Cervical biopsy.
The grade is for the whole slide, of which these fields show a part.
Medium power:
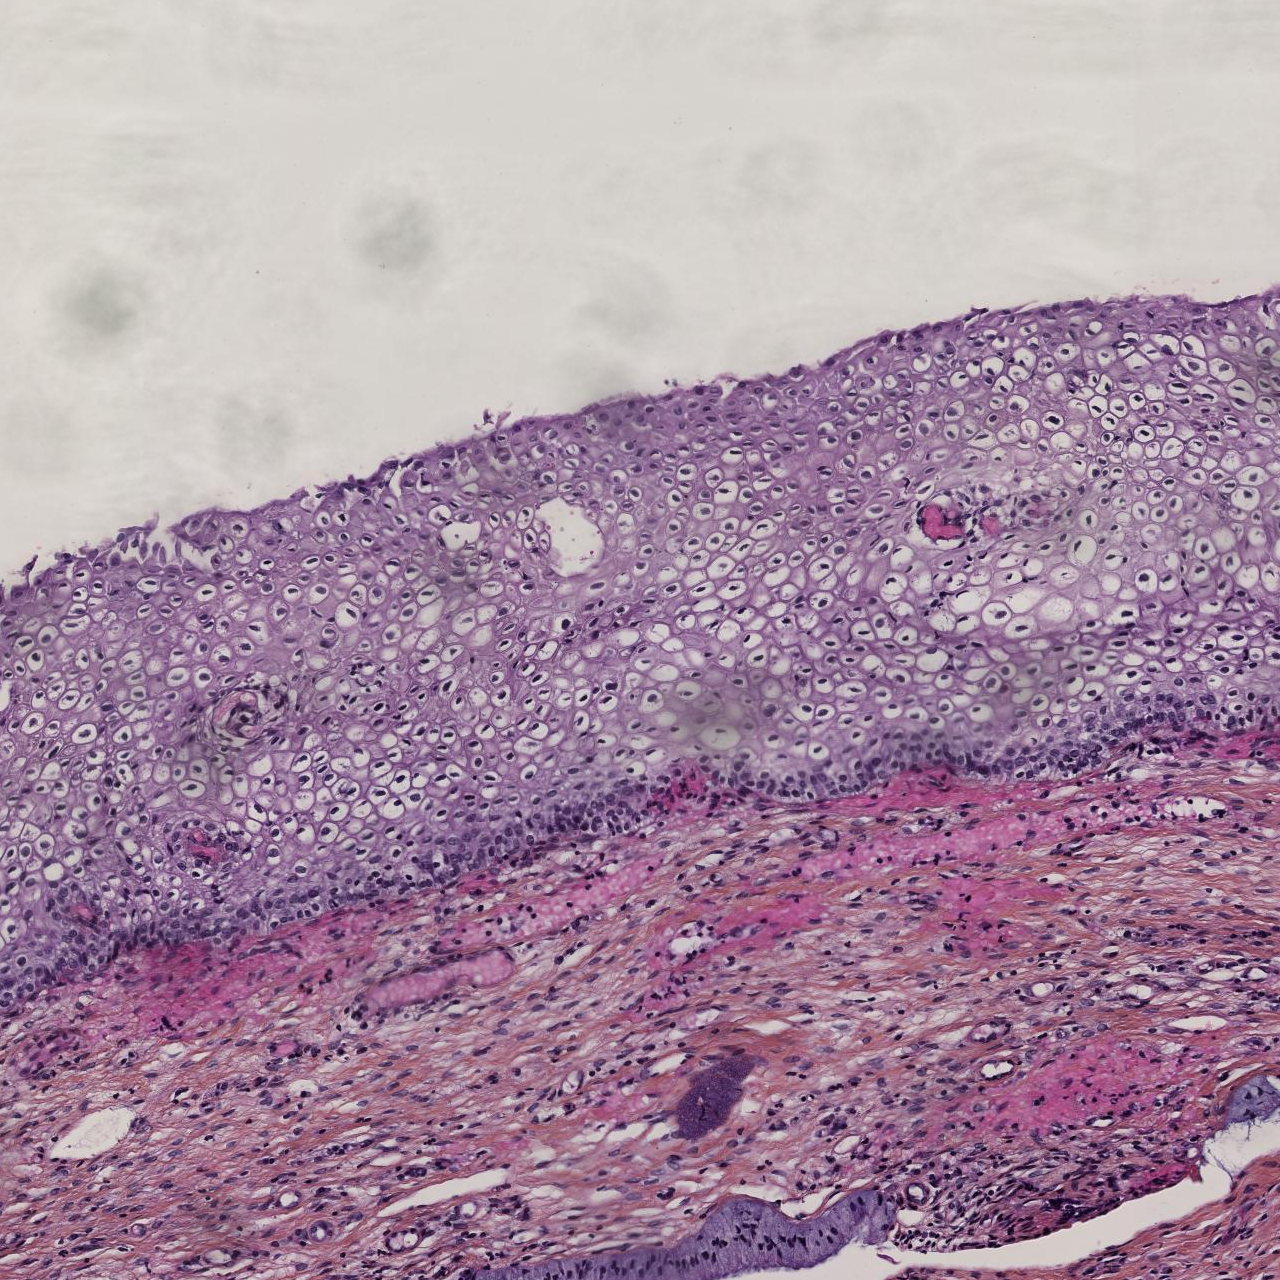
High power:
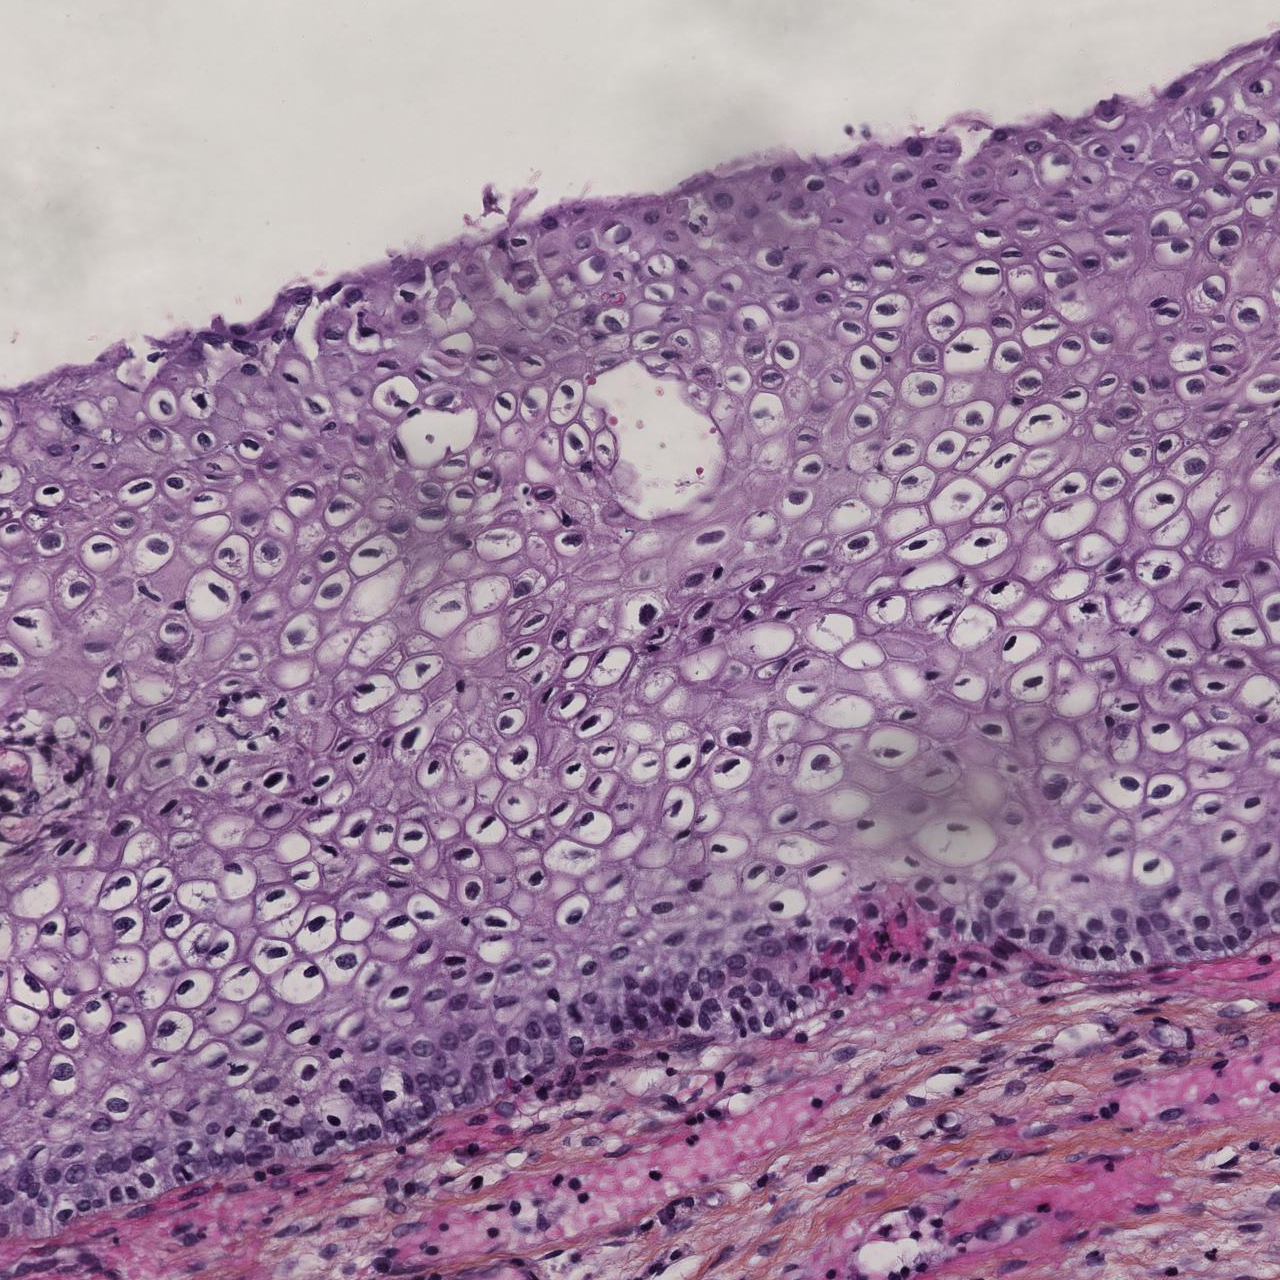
Most severe finding on the slide: LSIL (low-grade squamous intraepithelial lesion).